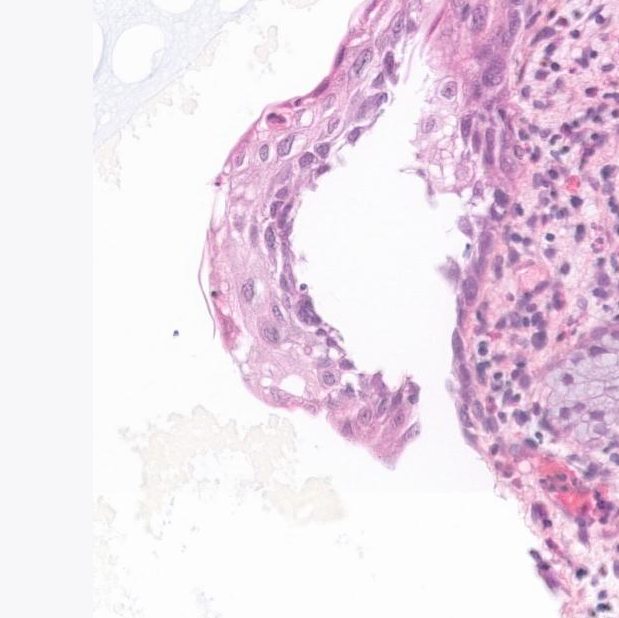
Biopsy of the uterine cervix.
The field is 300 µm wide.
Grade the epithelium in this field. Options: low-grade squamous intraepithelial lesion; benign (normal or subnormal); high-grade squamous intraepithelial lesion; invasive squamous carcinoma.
Low-grade squamous intraepithelial lesion.